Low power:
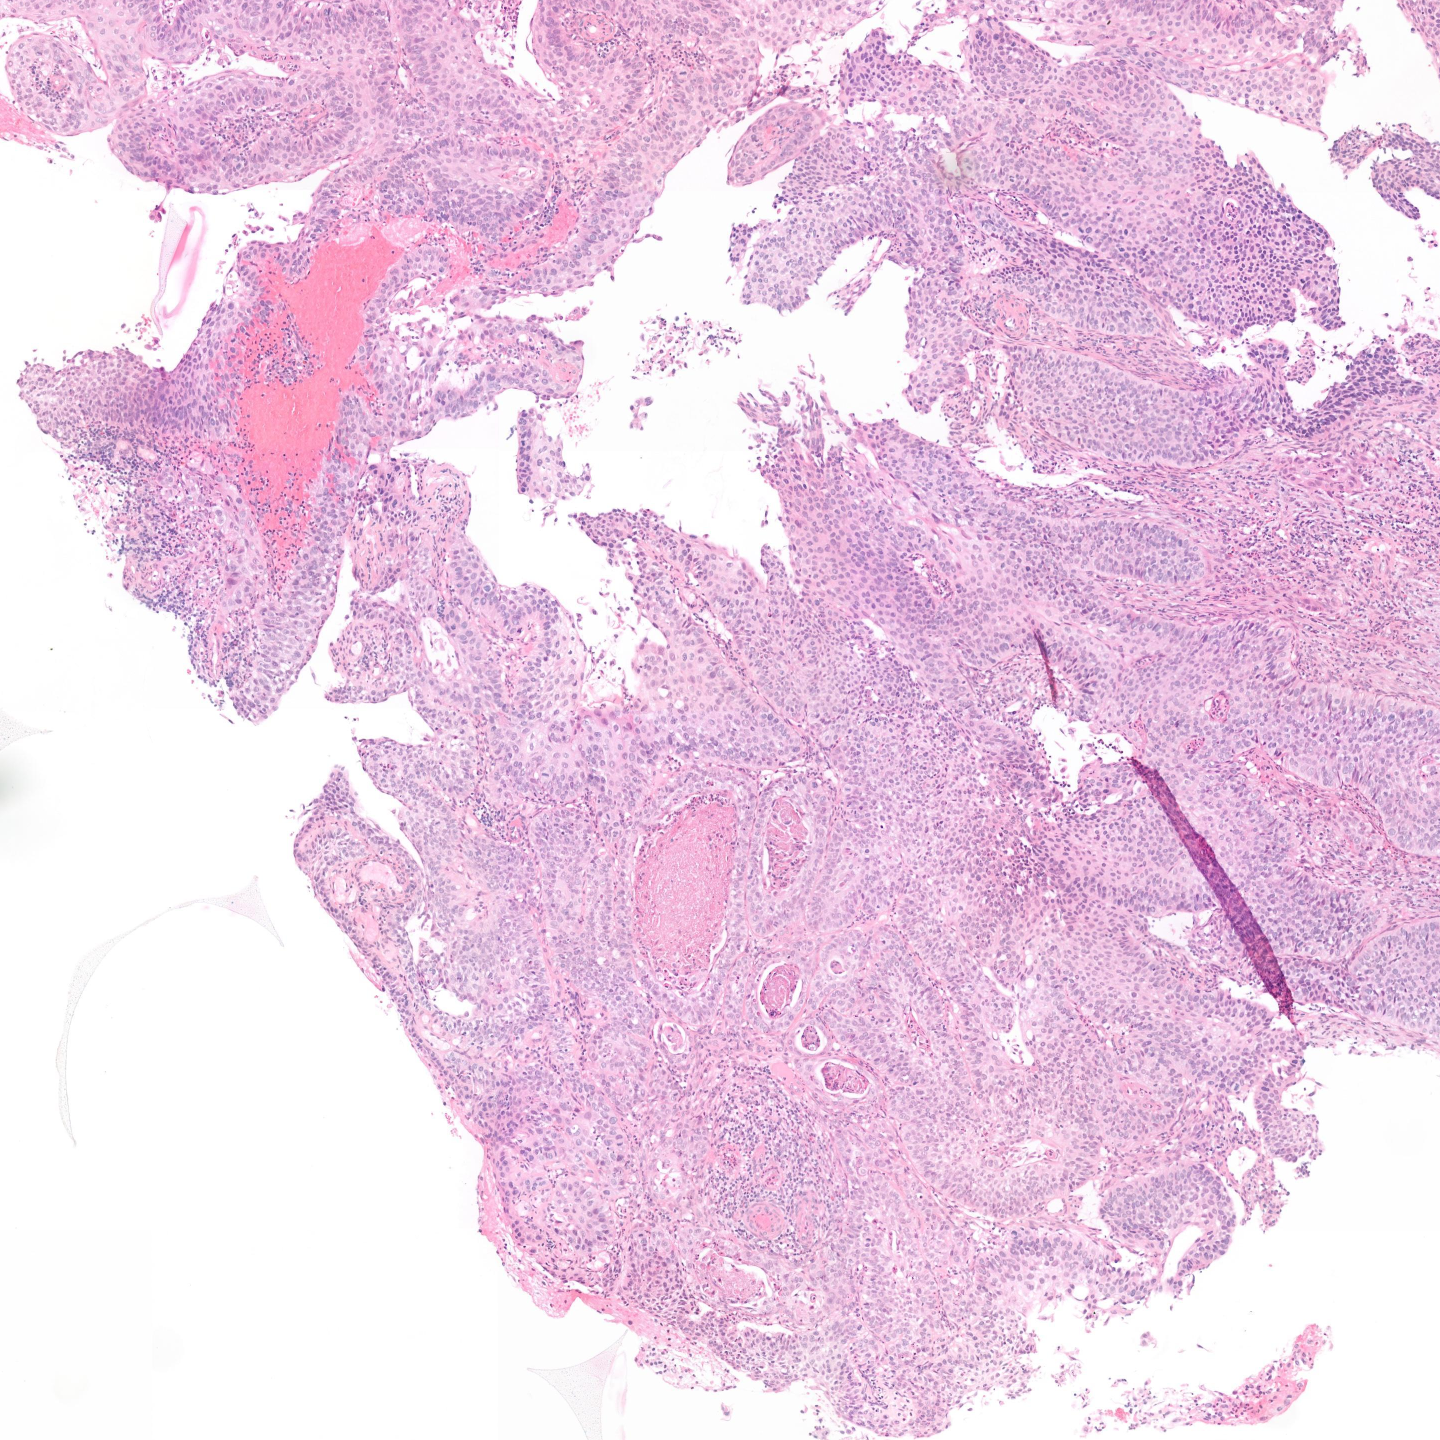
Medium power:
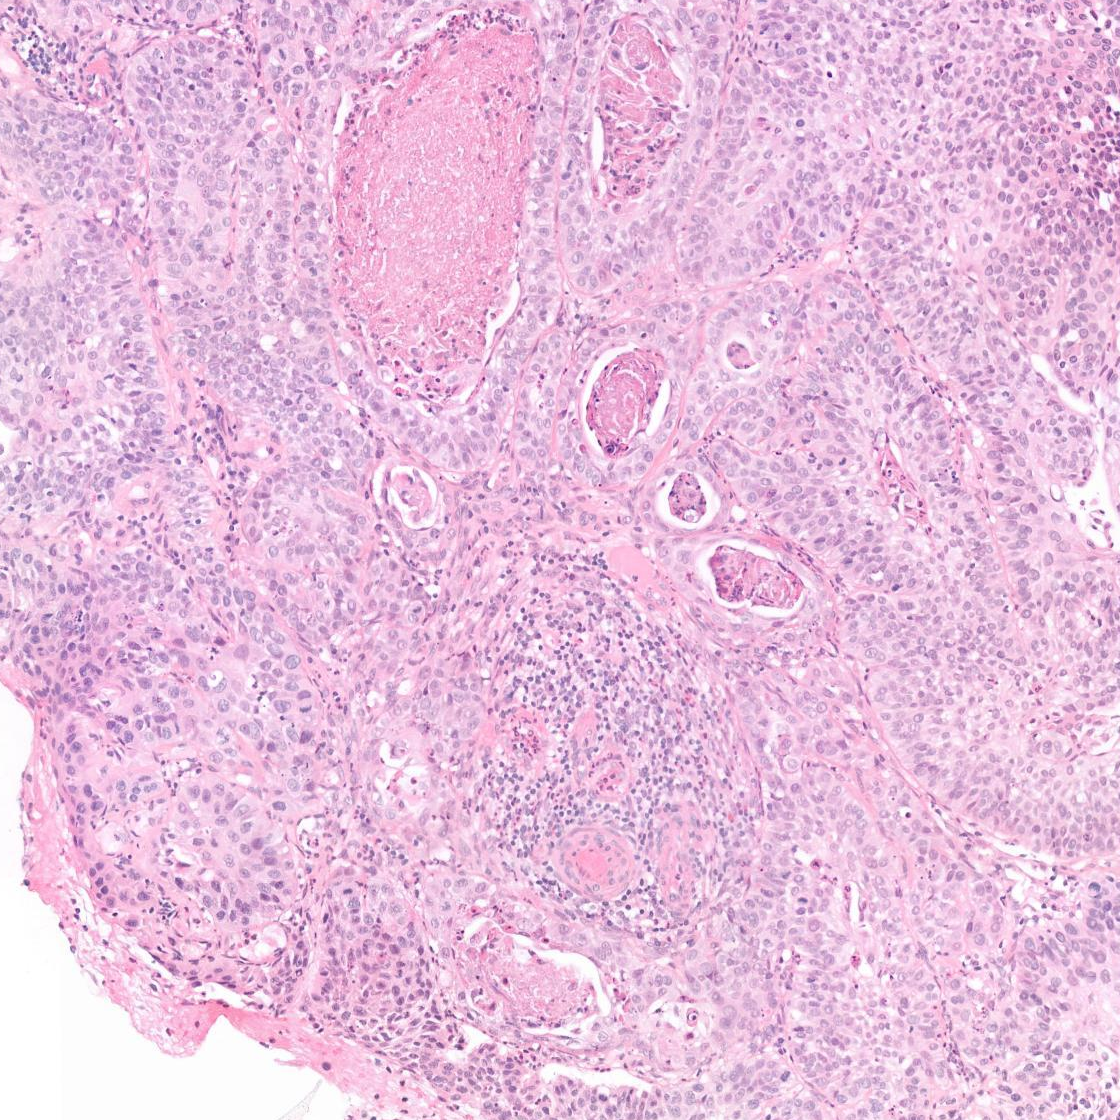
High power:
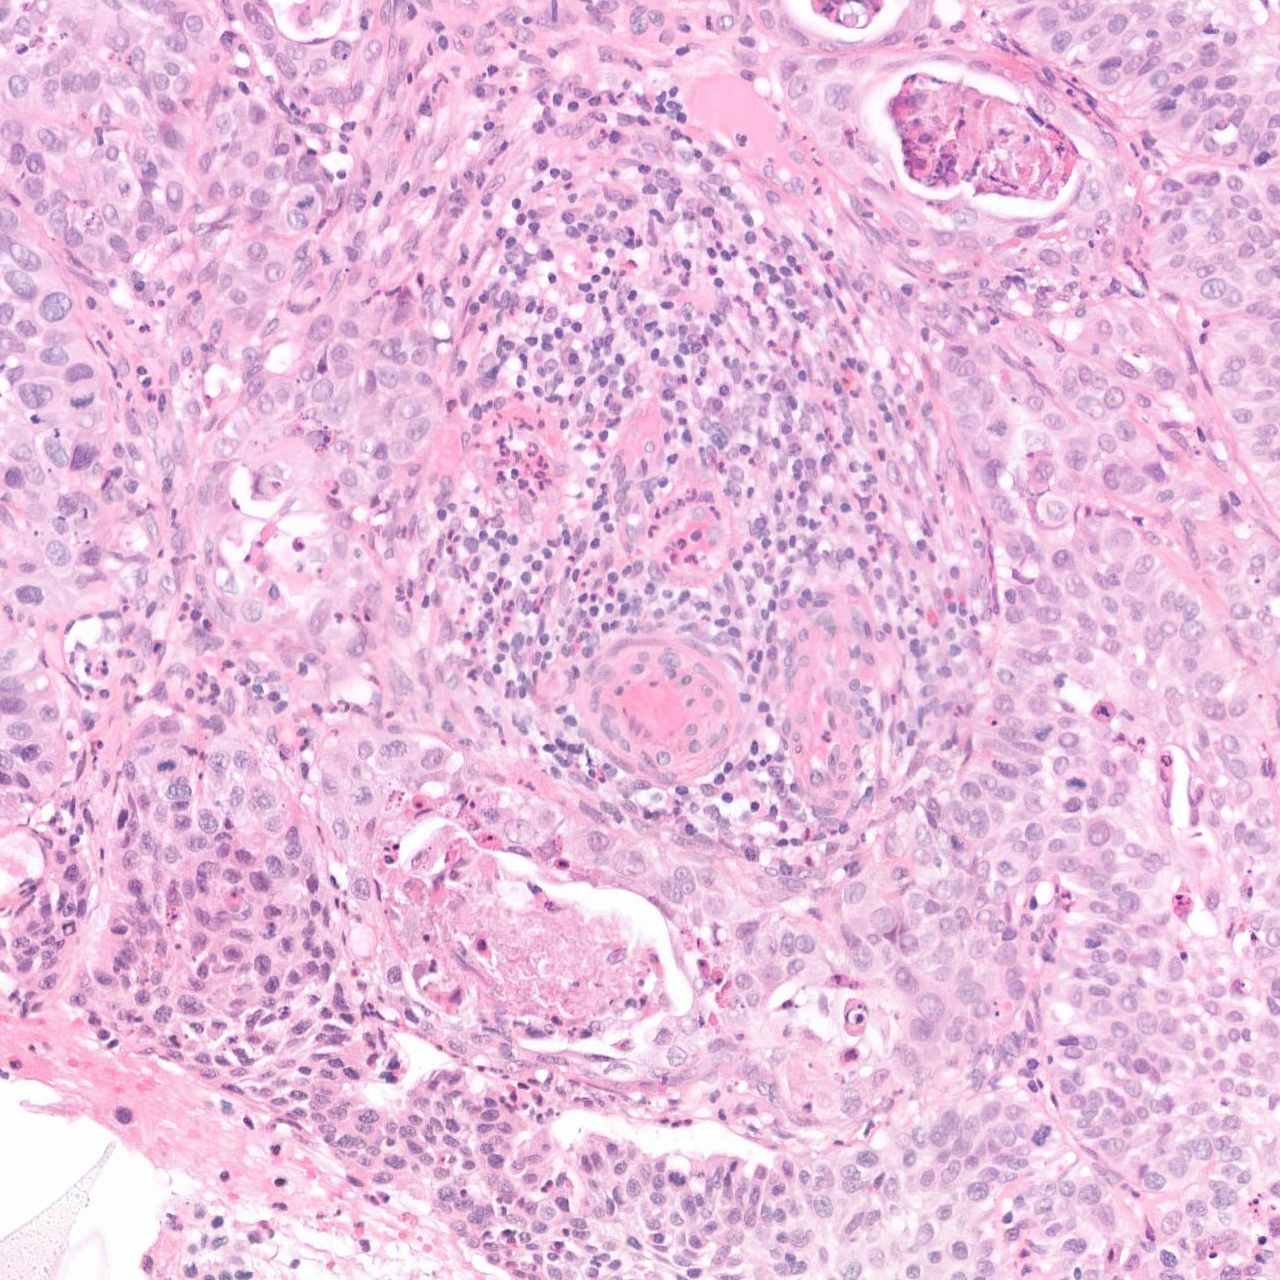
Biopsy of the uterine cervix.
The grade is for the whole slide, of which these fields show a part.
Slide grade: invasive cancer (squamous carcinoma).